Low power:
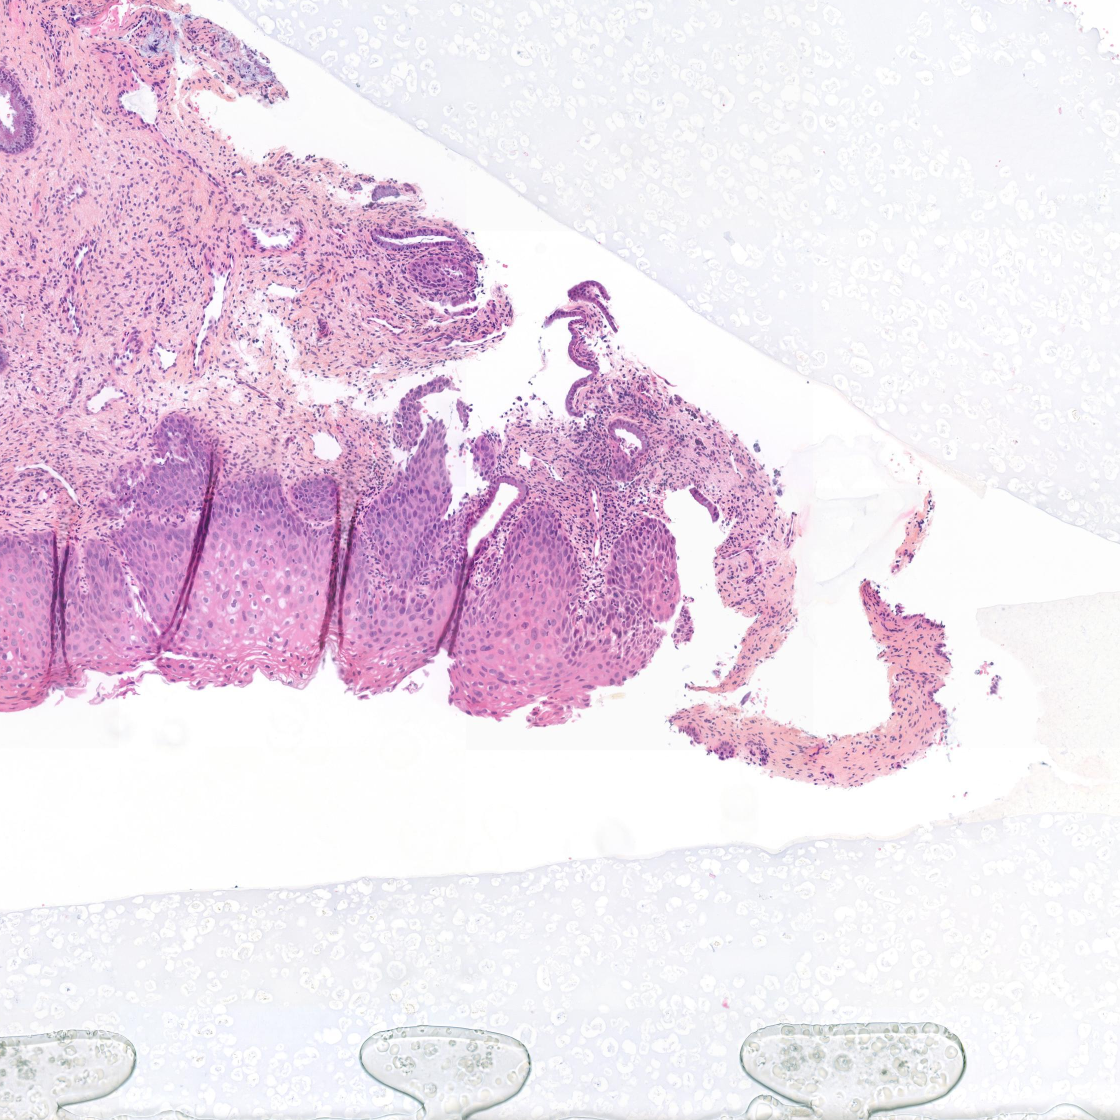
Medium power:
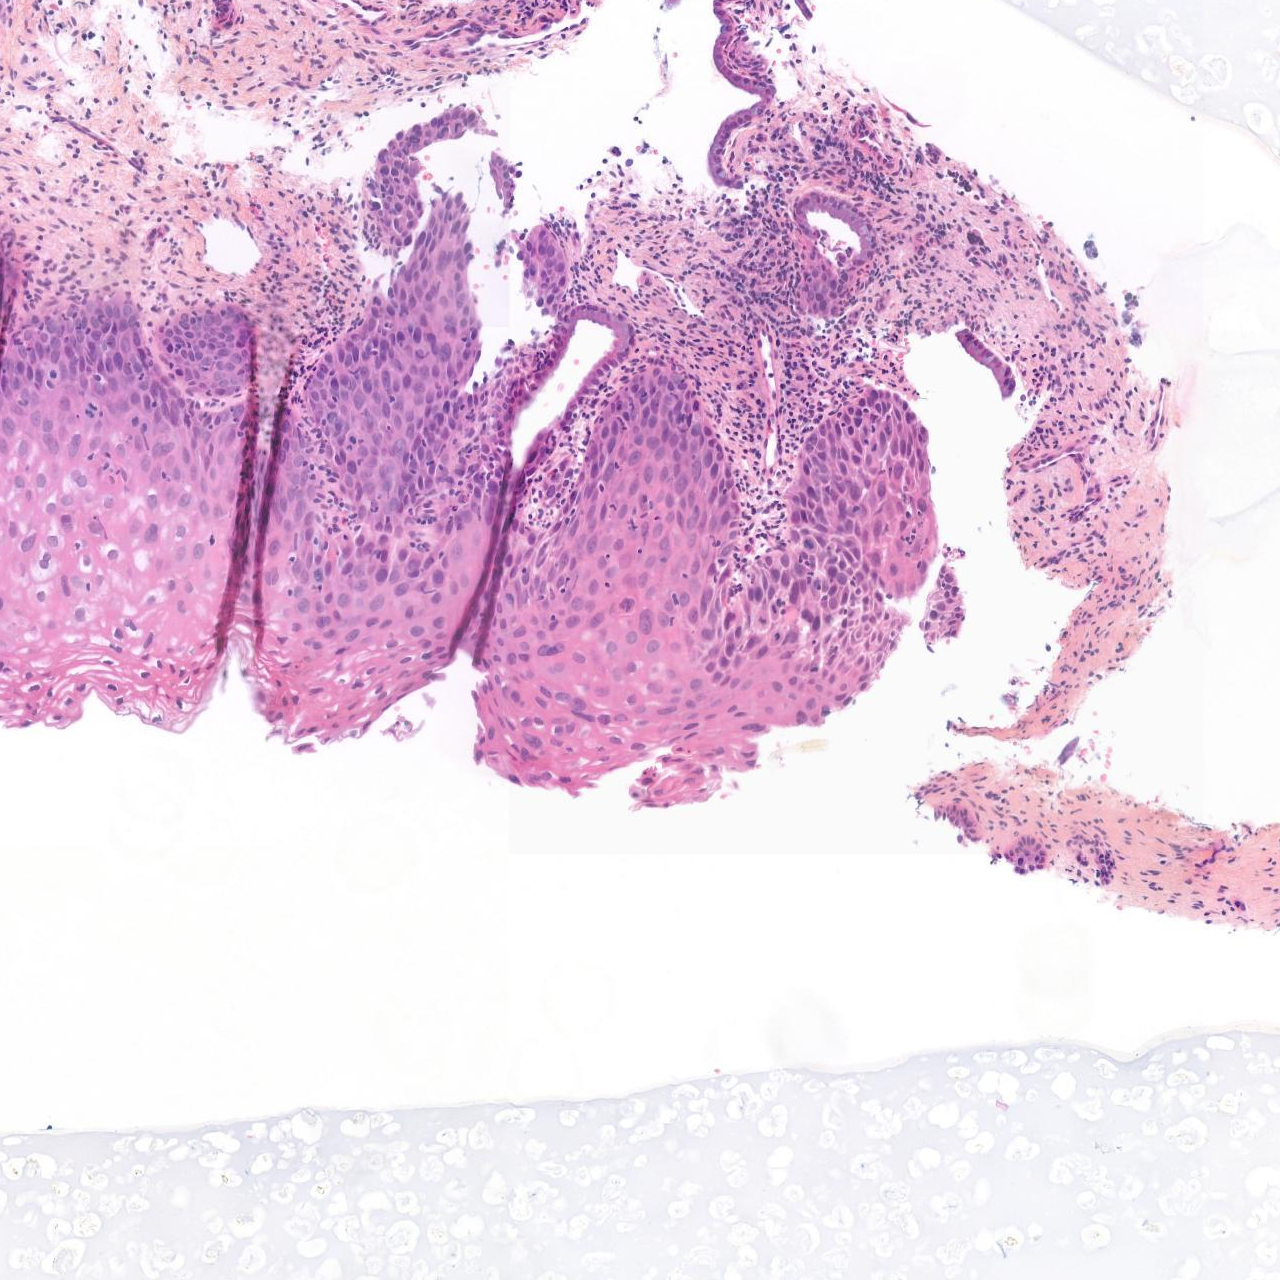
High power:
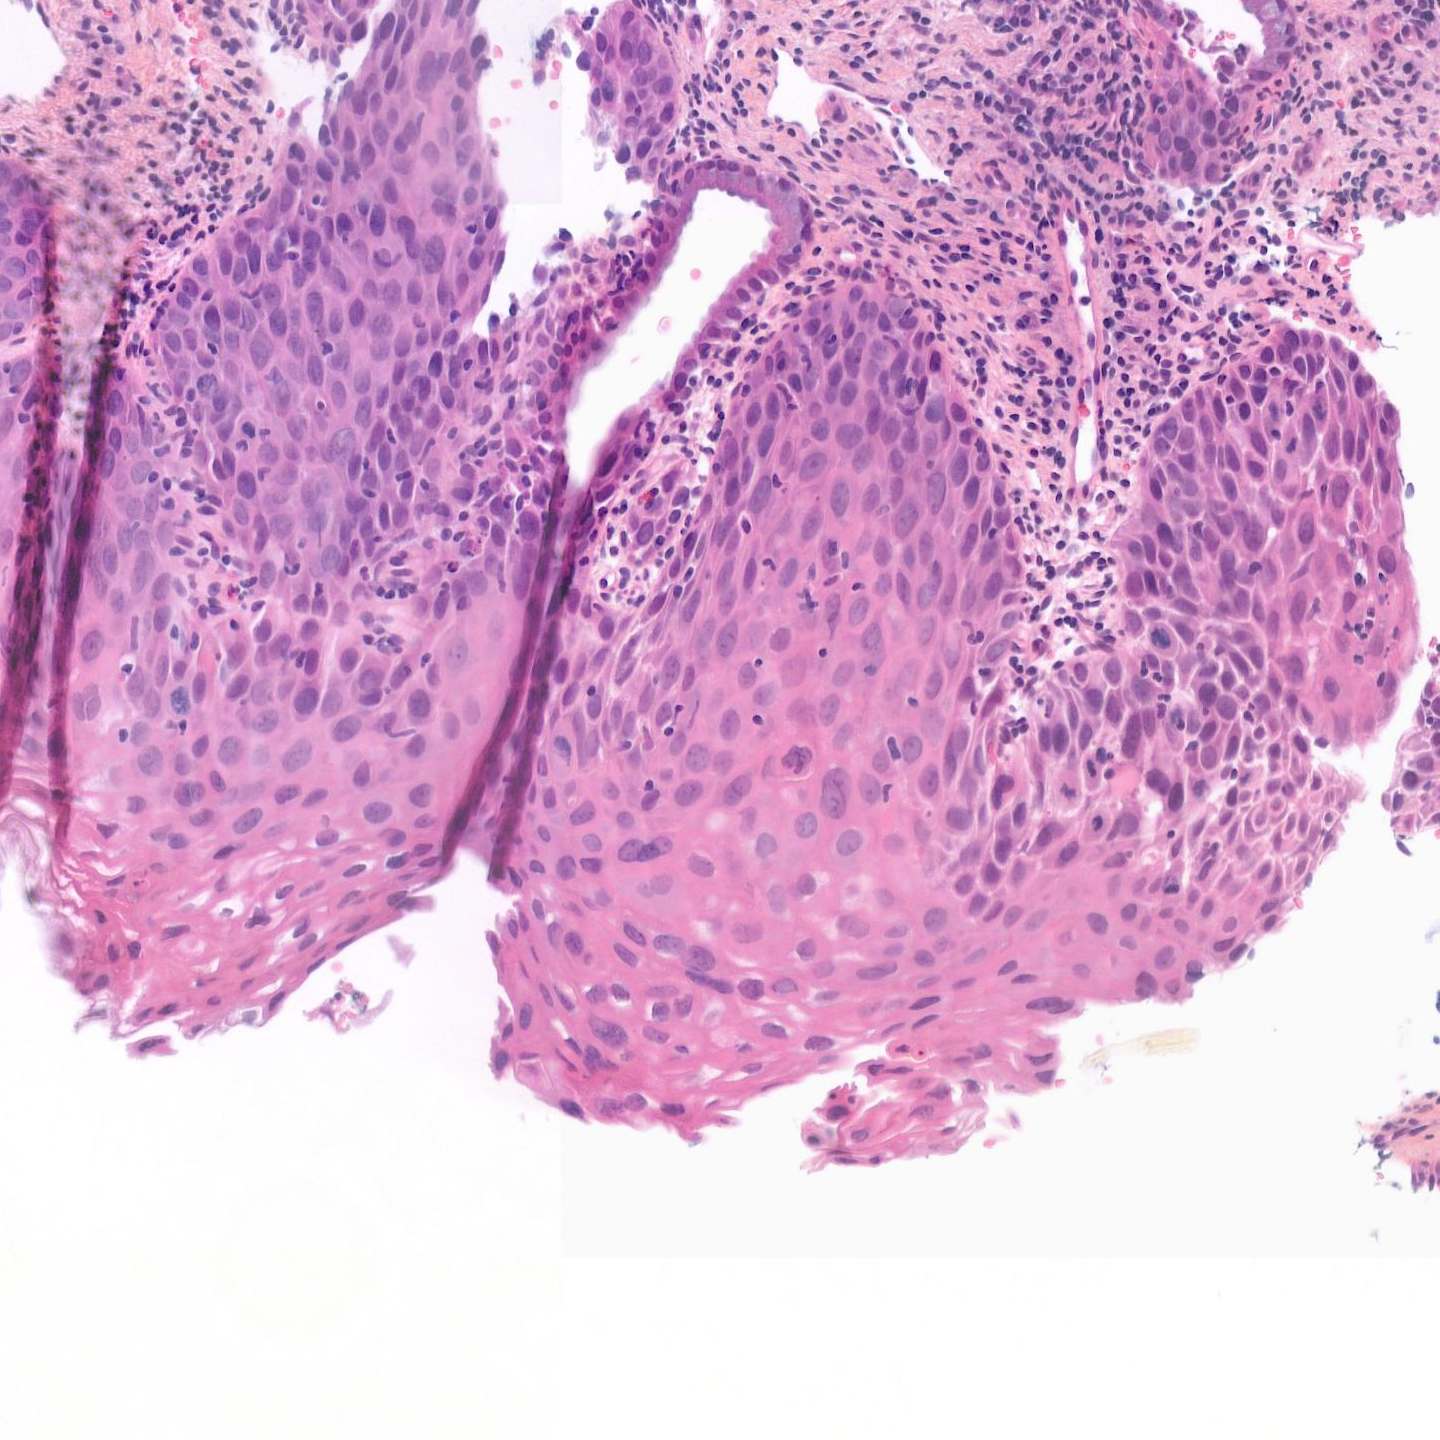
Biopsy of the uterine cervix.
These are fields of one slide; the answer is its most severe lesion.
Most severe finding on the slide: LSIL (low-grade squamous intraepithelial lesion).